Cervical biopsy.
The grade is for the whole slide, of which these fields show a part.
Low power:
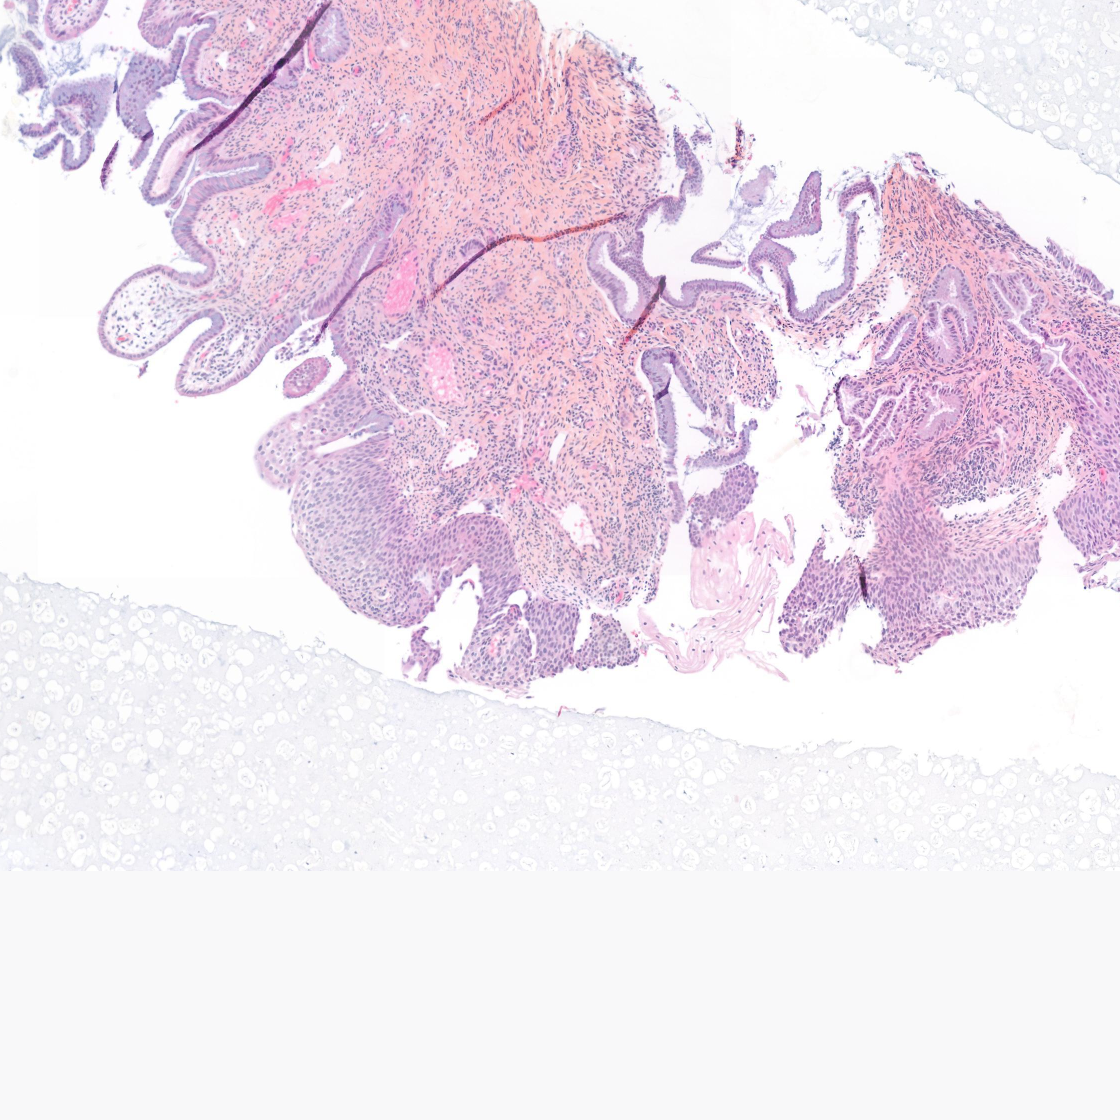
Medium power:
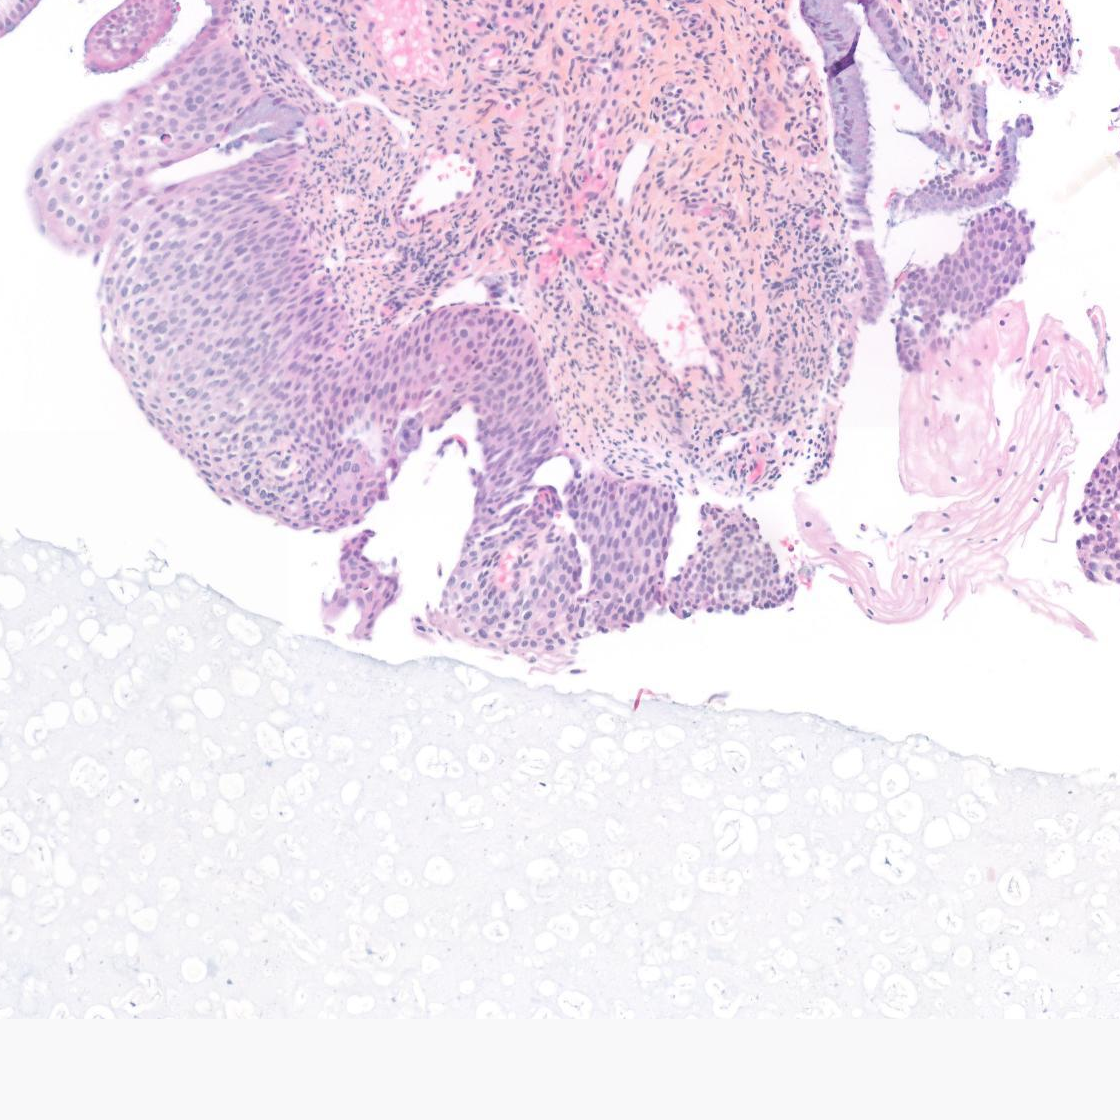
Slide grade: high-grade squamous intraepithelial lesion.